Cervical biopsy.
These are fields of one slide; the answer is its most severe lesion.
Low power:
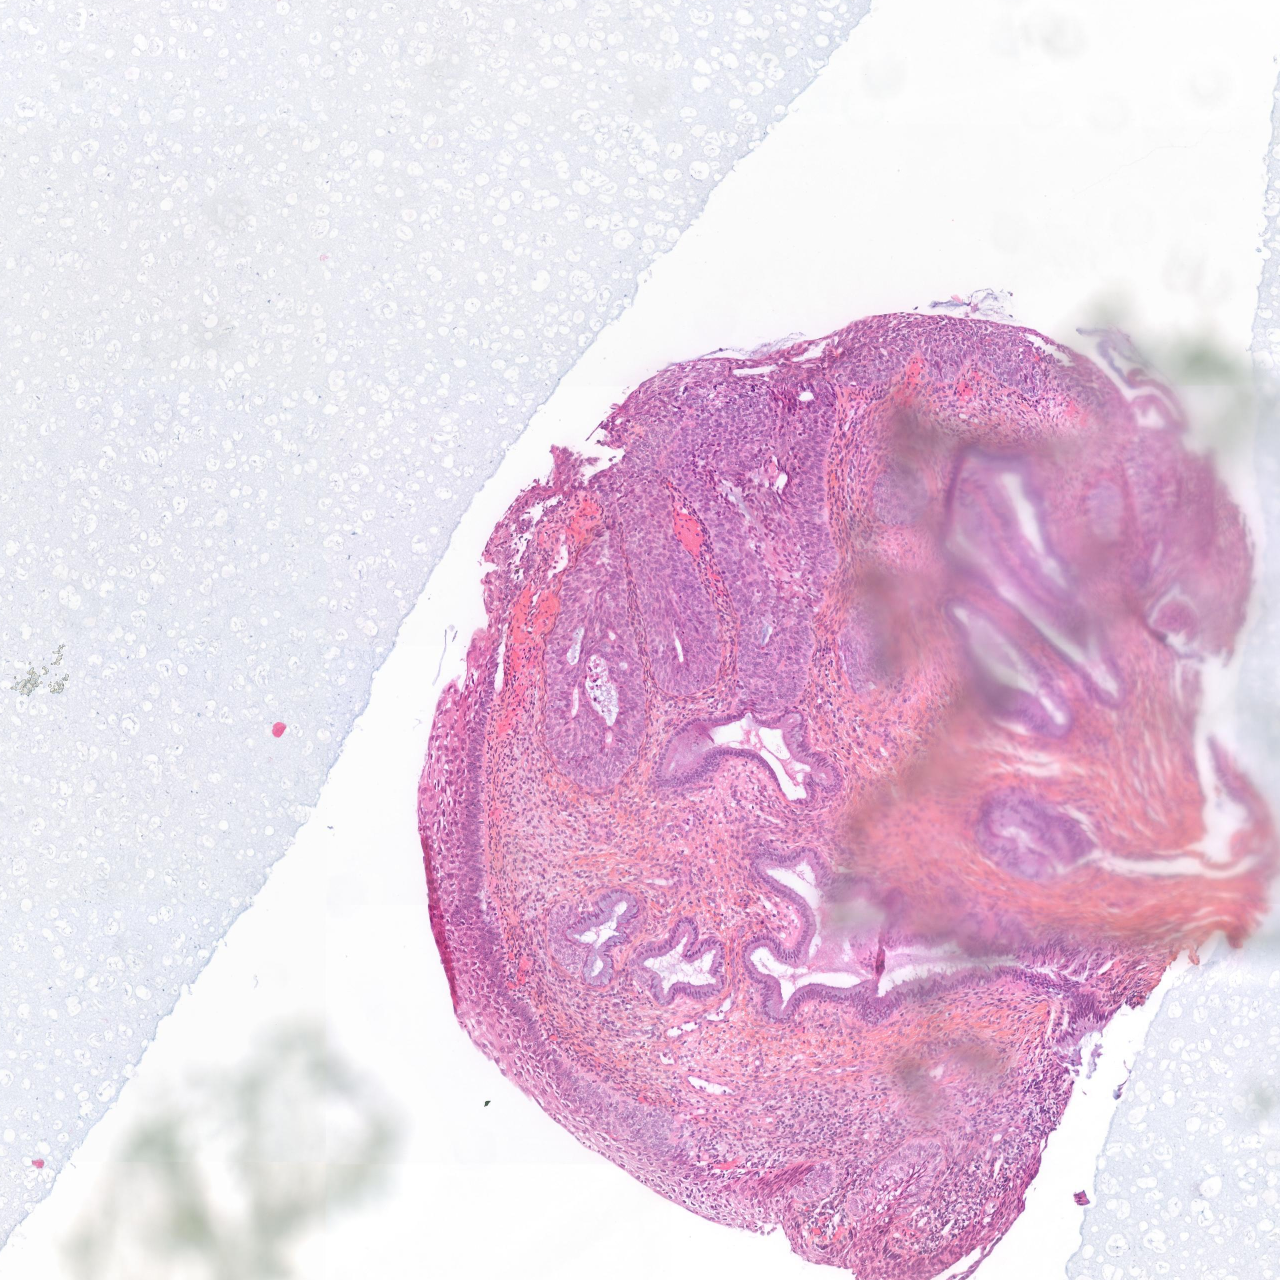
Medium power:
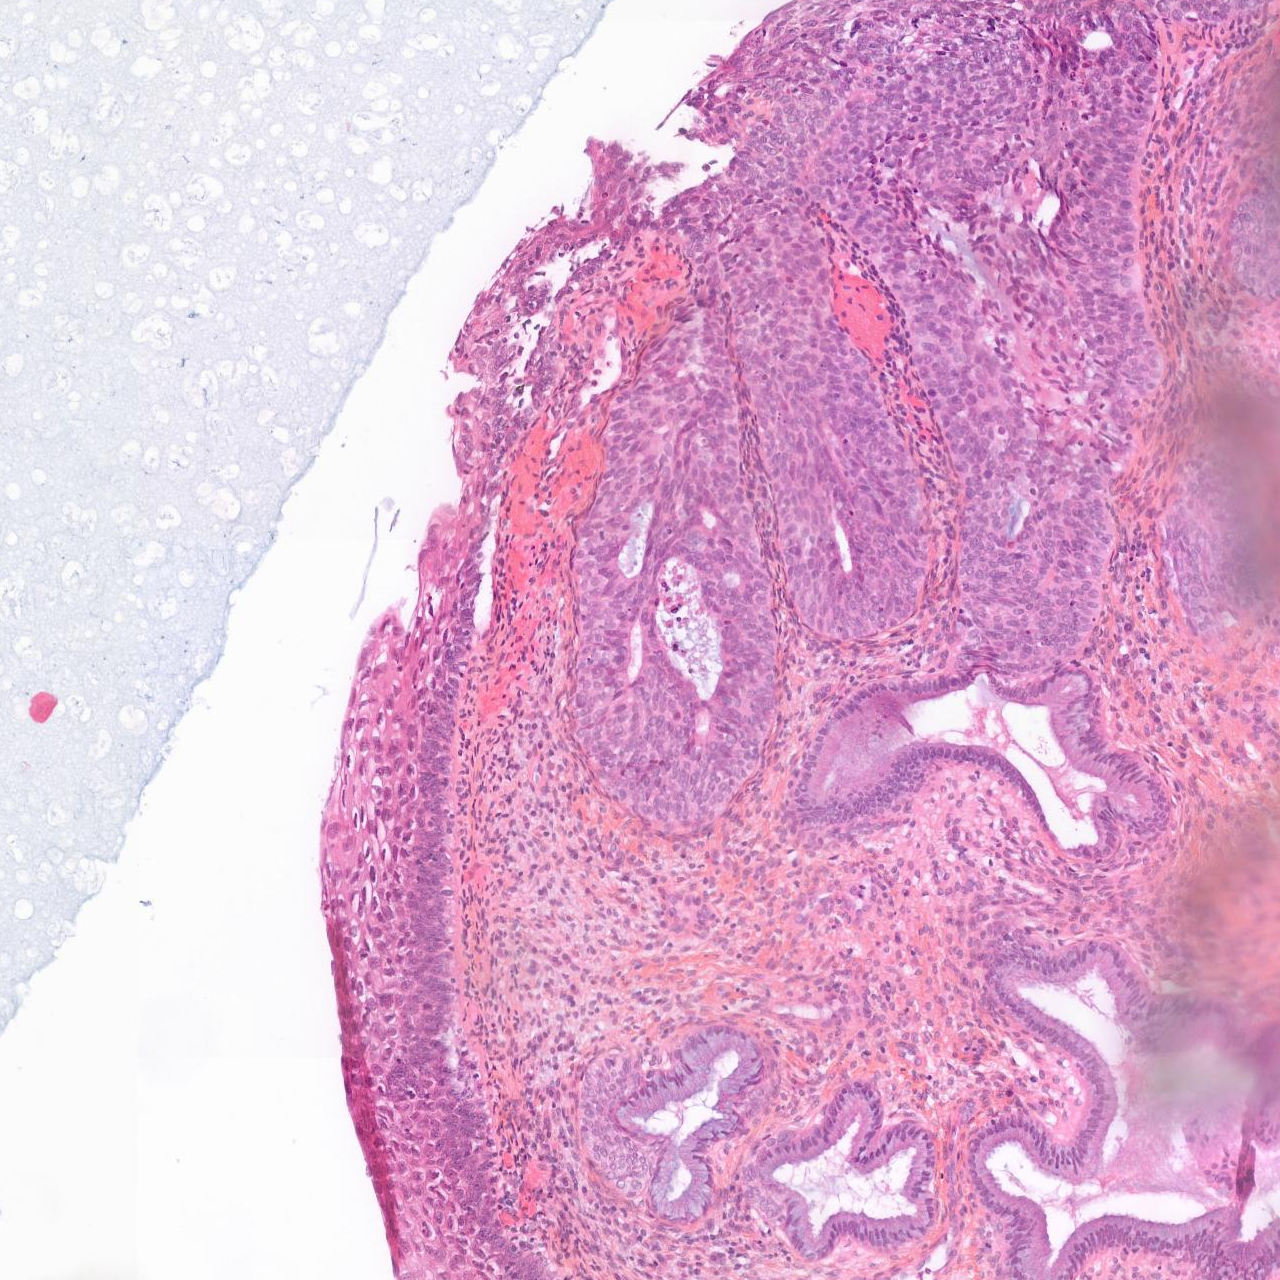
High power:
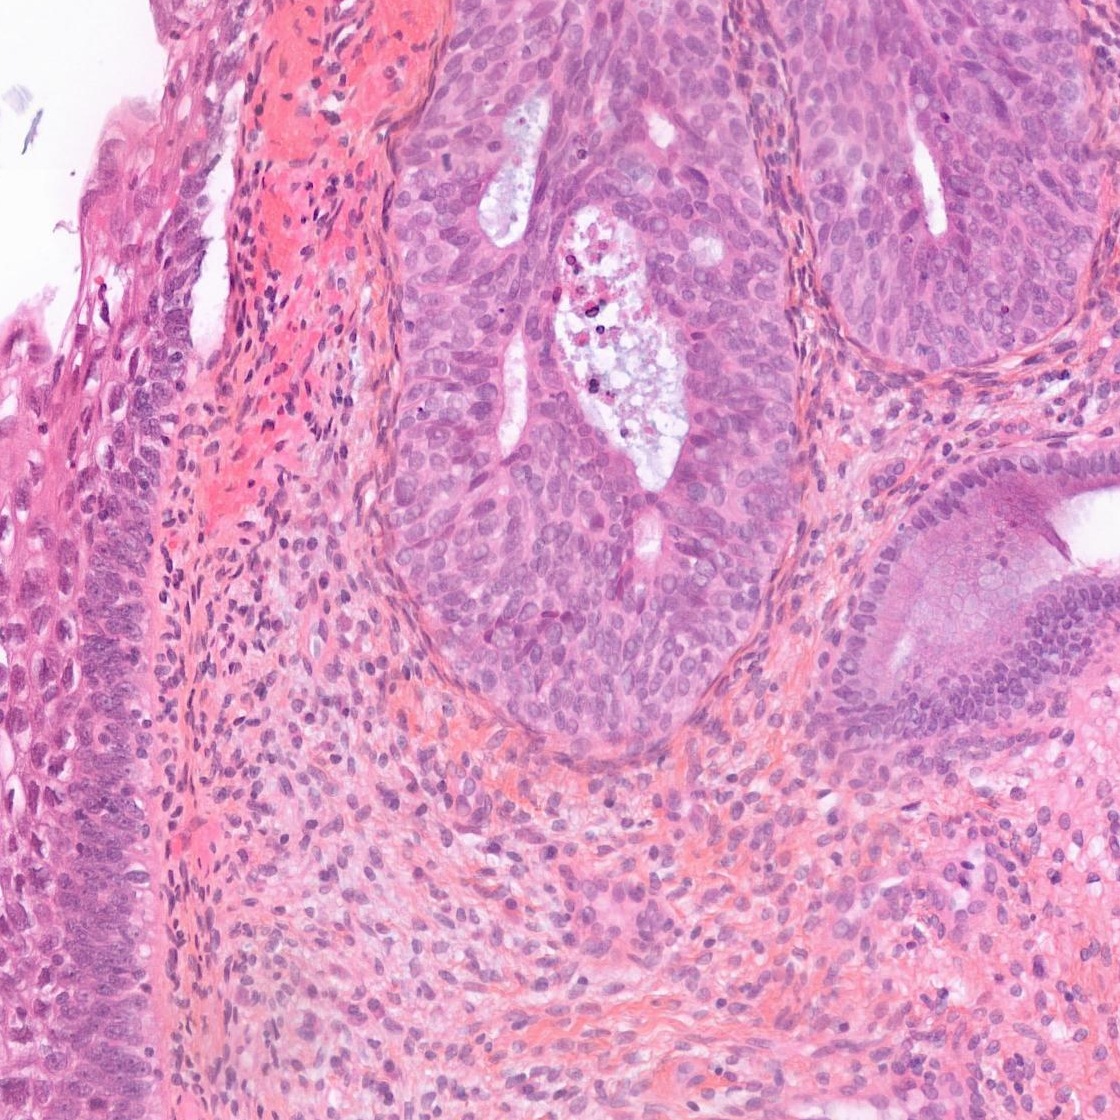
Slide grade: high-grade squamous intraepithelial lesion.